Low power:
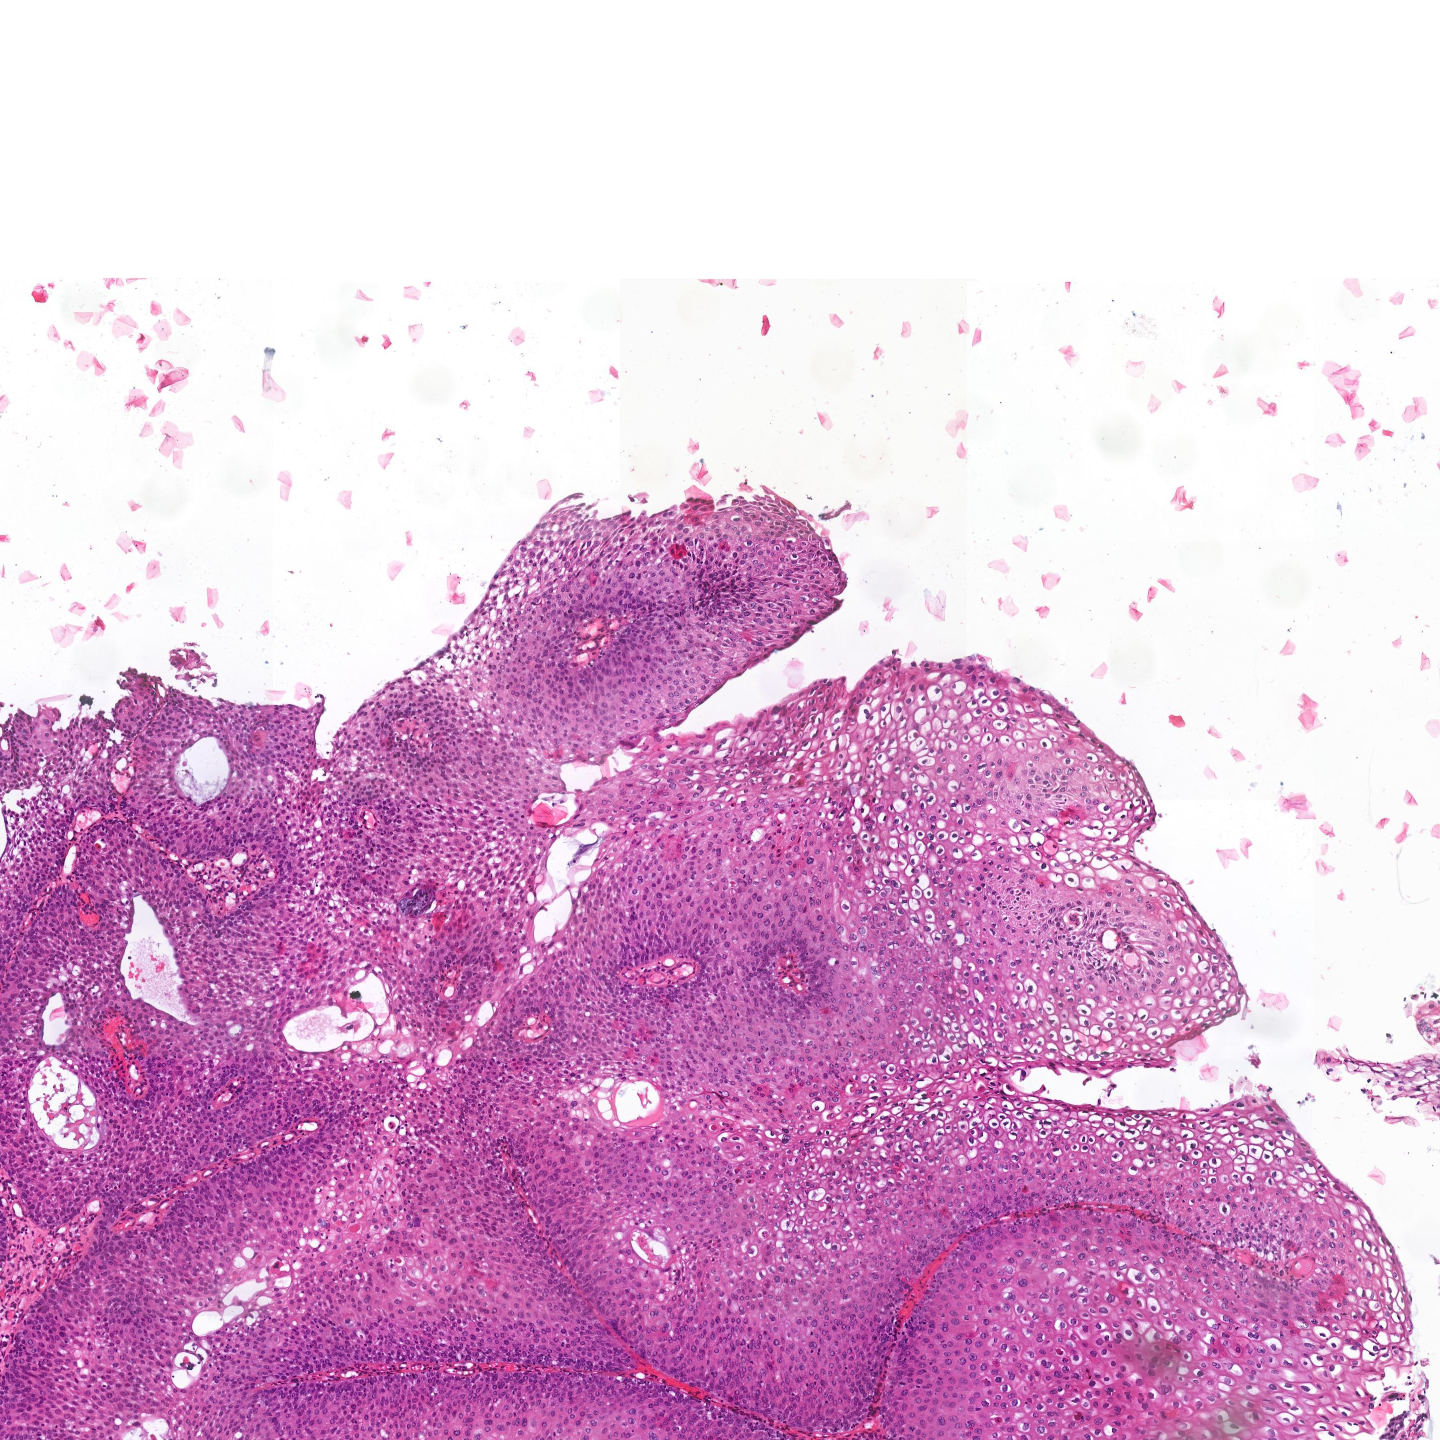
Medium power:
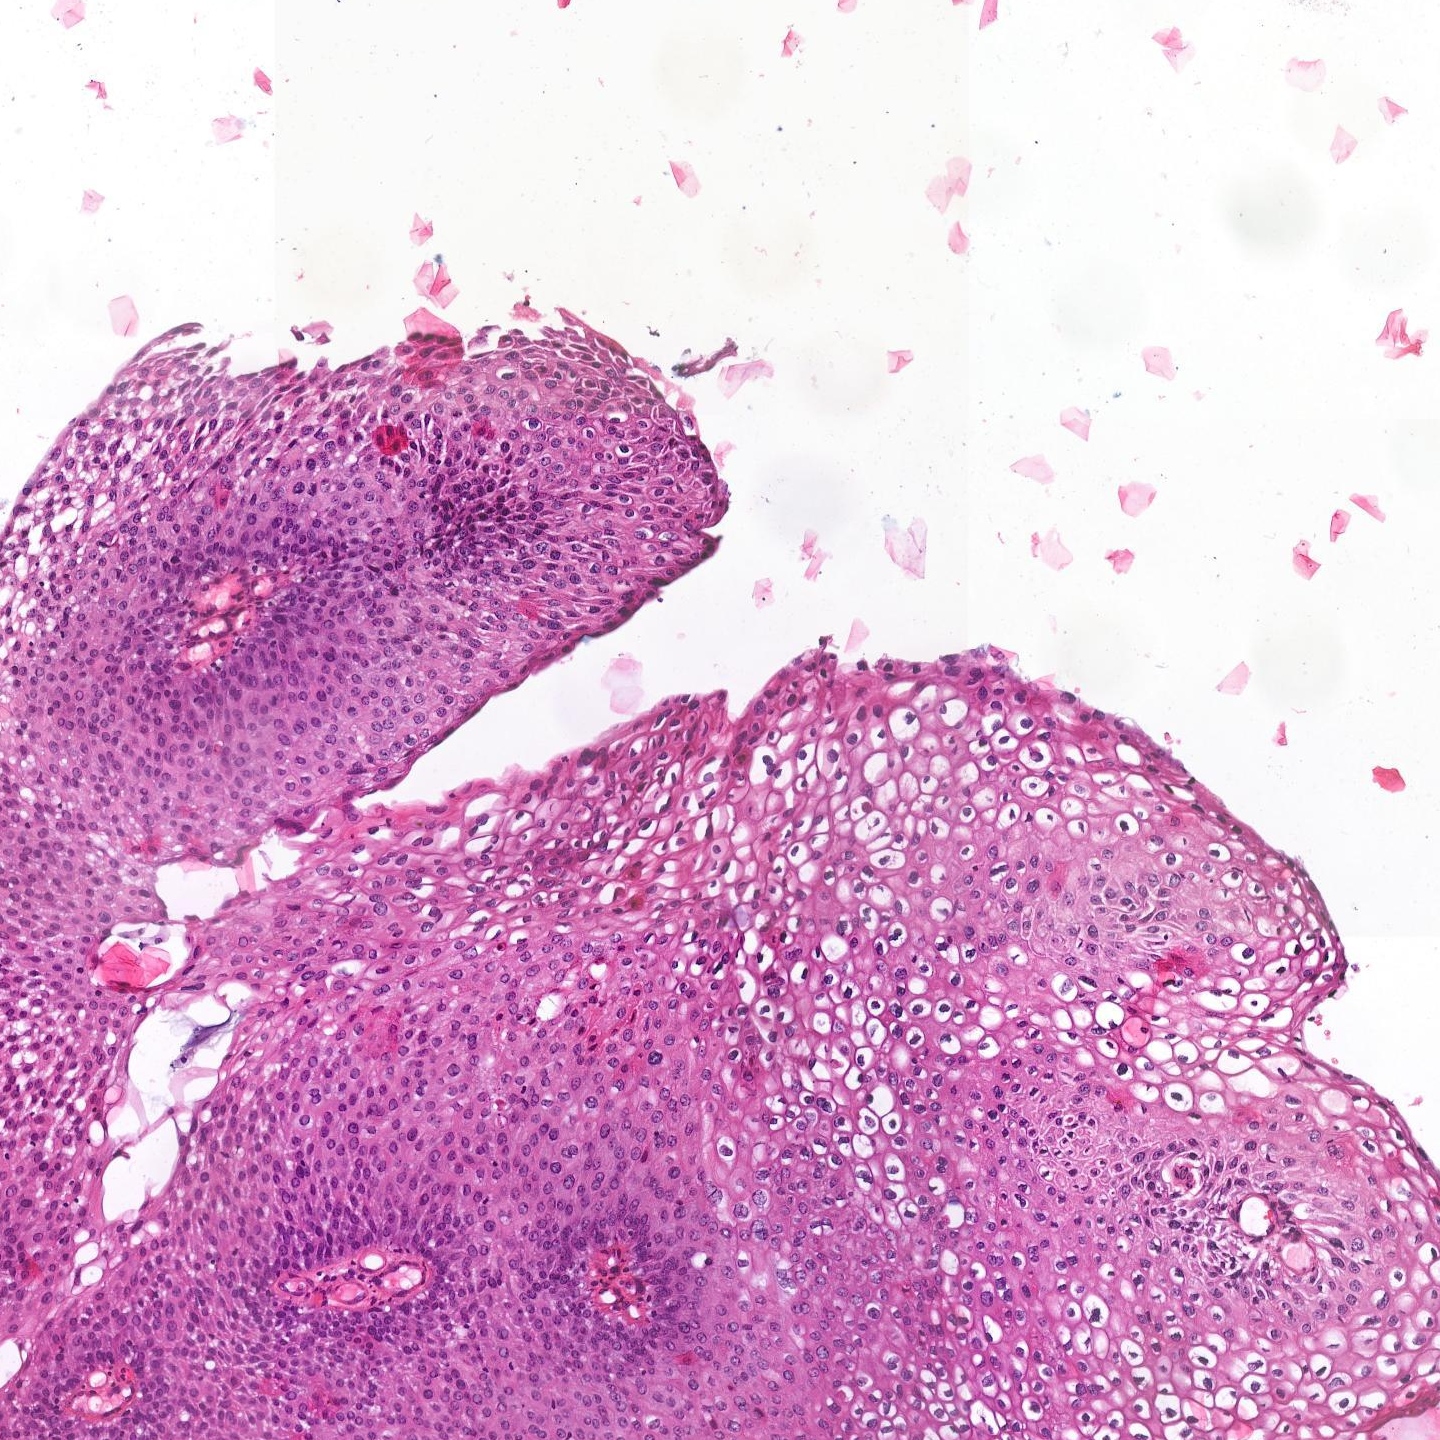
Cervical biopsy.
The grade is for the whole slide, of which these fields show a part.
Most severe finding on the slide: low-grade squamous intraepithelial lesion.